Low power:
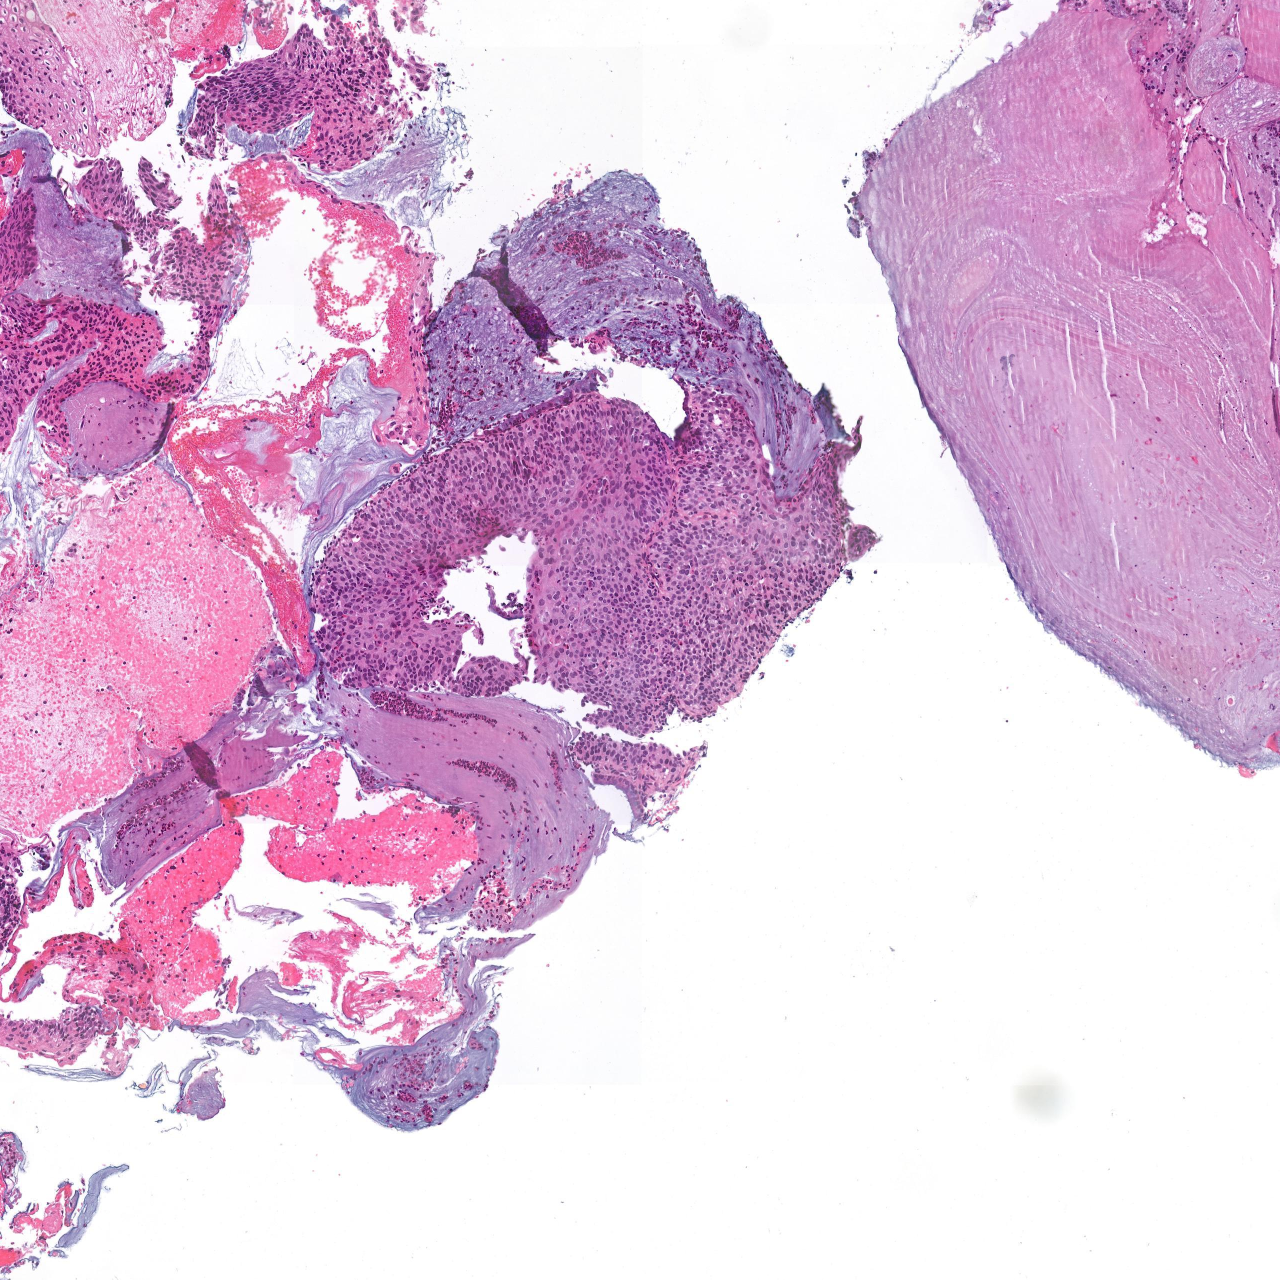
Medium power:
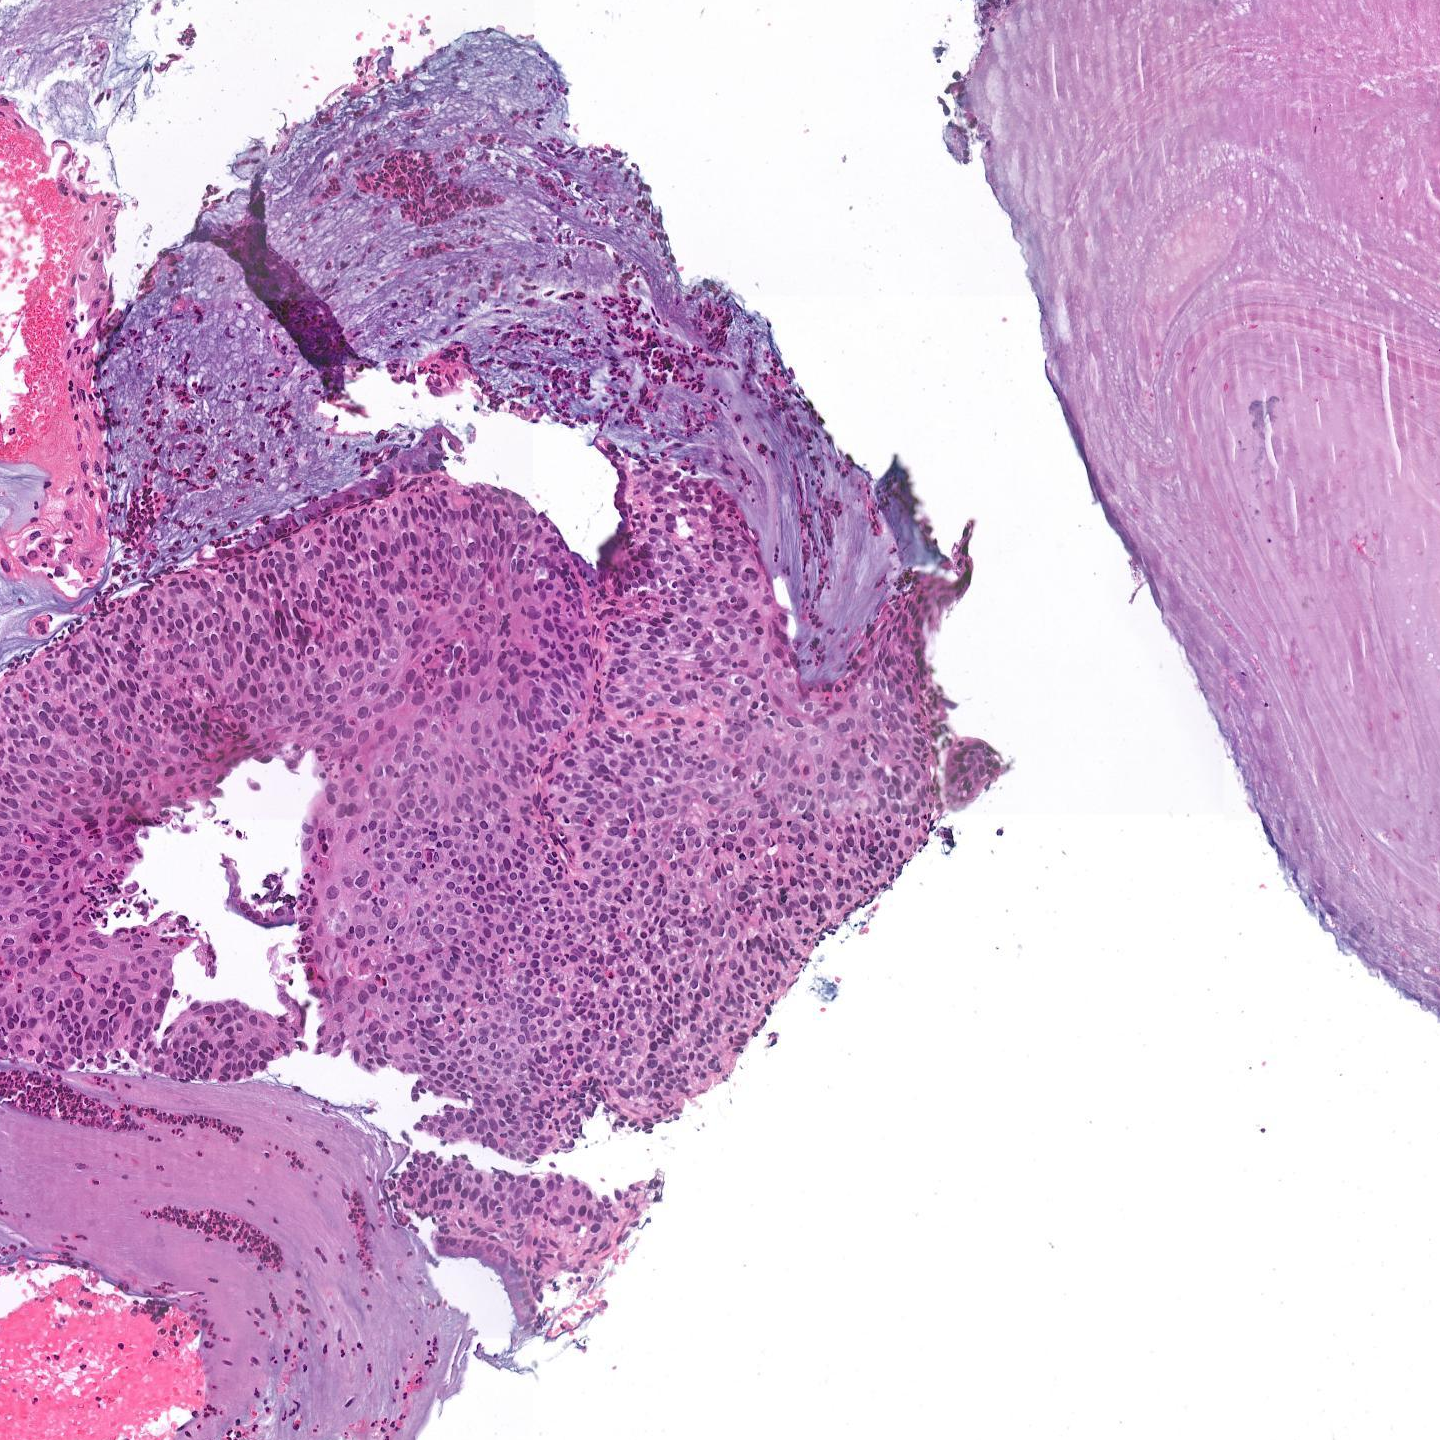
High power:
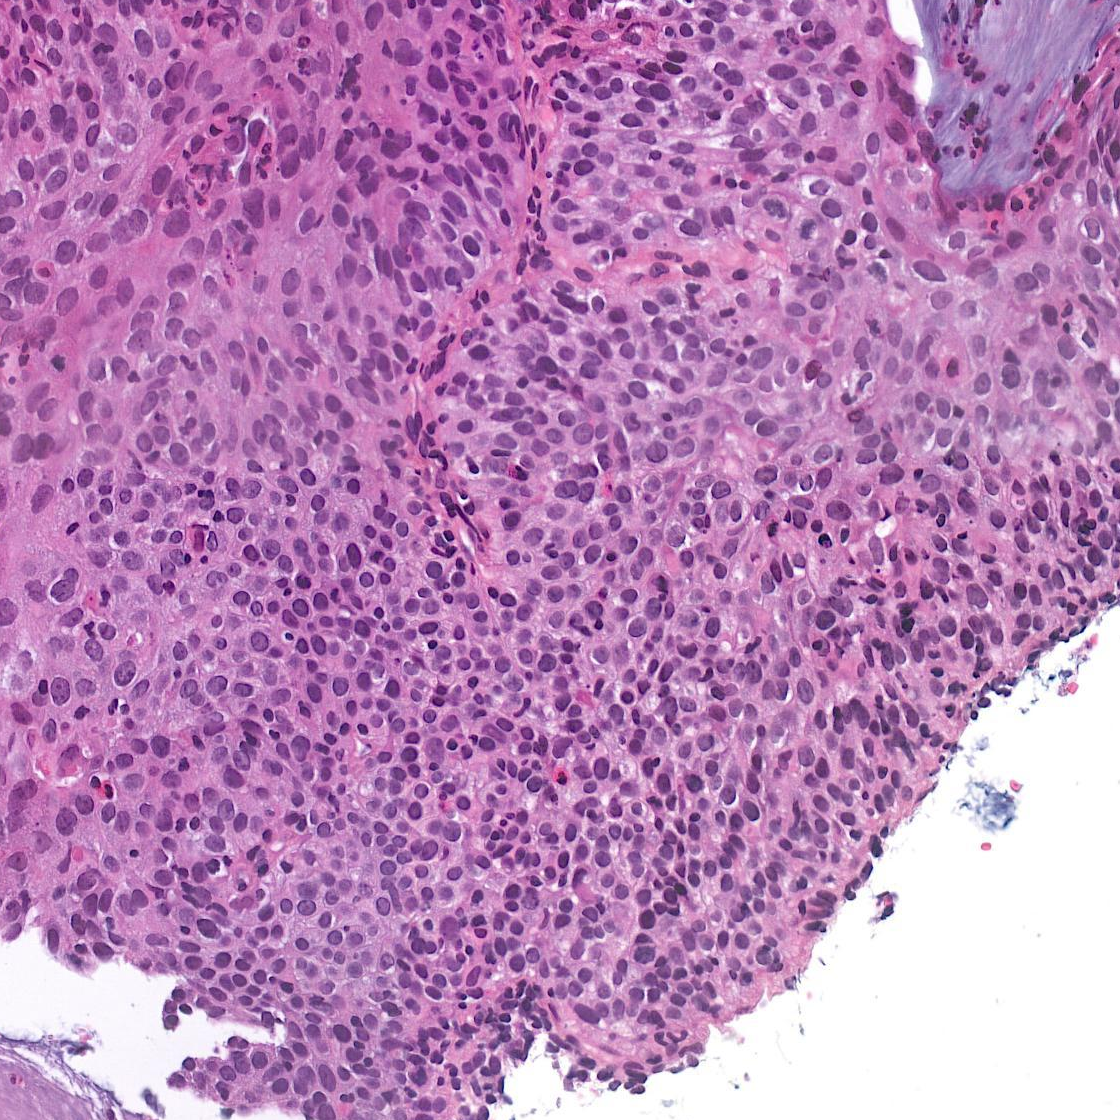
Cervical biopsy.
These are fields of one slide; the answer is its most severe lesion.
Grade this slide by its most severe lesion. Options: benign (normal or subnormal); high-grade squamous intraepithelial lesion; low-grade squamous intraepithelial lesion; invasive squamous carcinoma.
High-grade squamous intraepithelial lesion.